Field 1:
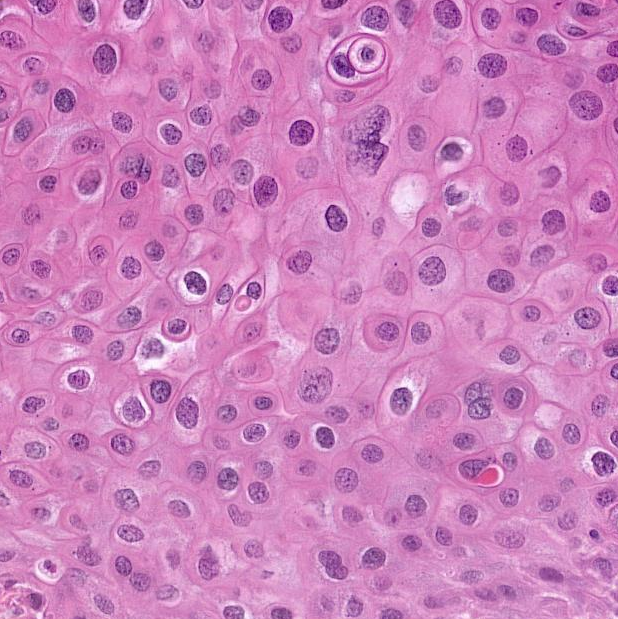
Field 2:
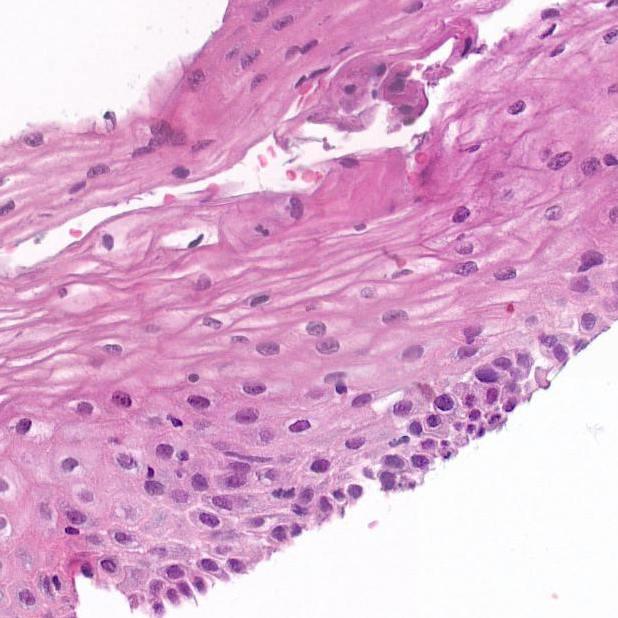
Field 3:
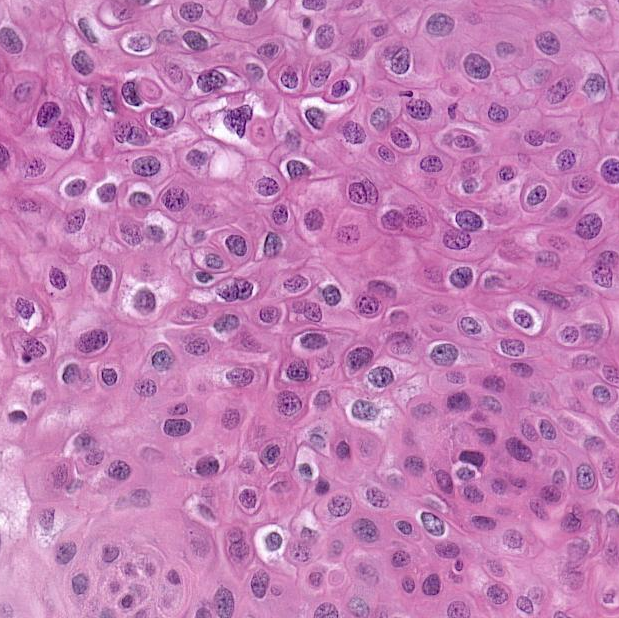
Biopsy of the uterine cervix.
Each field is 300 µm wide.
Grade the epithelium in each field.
Field 1: LSIL (low-grade squamous intraepithelial lesion).
Field 2: benign (normal or subnormal).
Field 3: LSIL (low-grade squamous intraepithelial lesion).